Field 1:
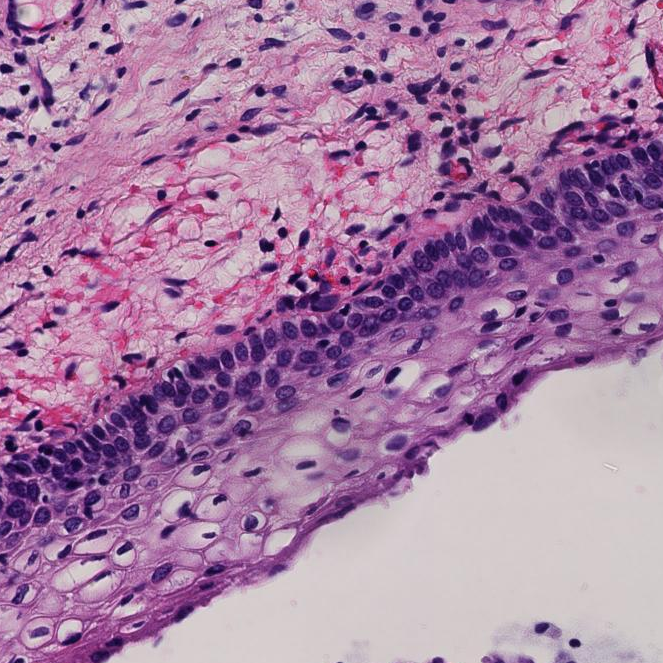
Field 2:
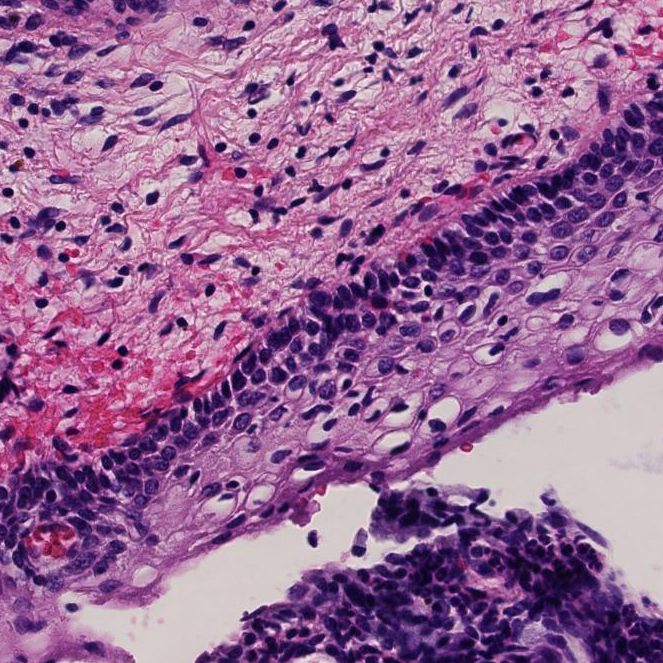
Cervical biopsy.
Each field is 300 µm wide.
Field 1: LSIL (low-grade squamous intraepithelial lesion).
Field 2: LSIL (low-grade squamous intraepithelial lesion).